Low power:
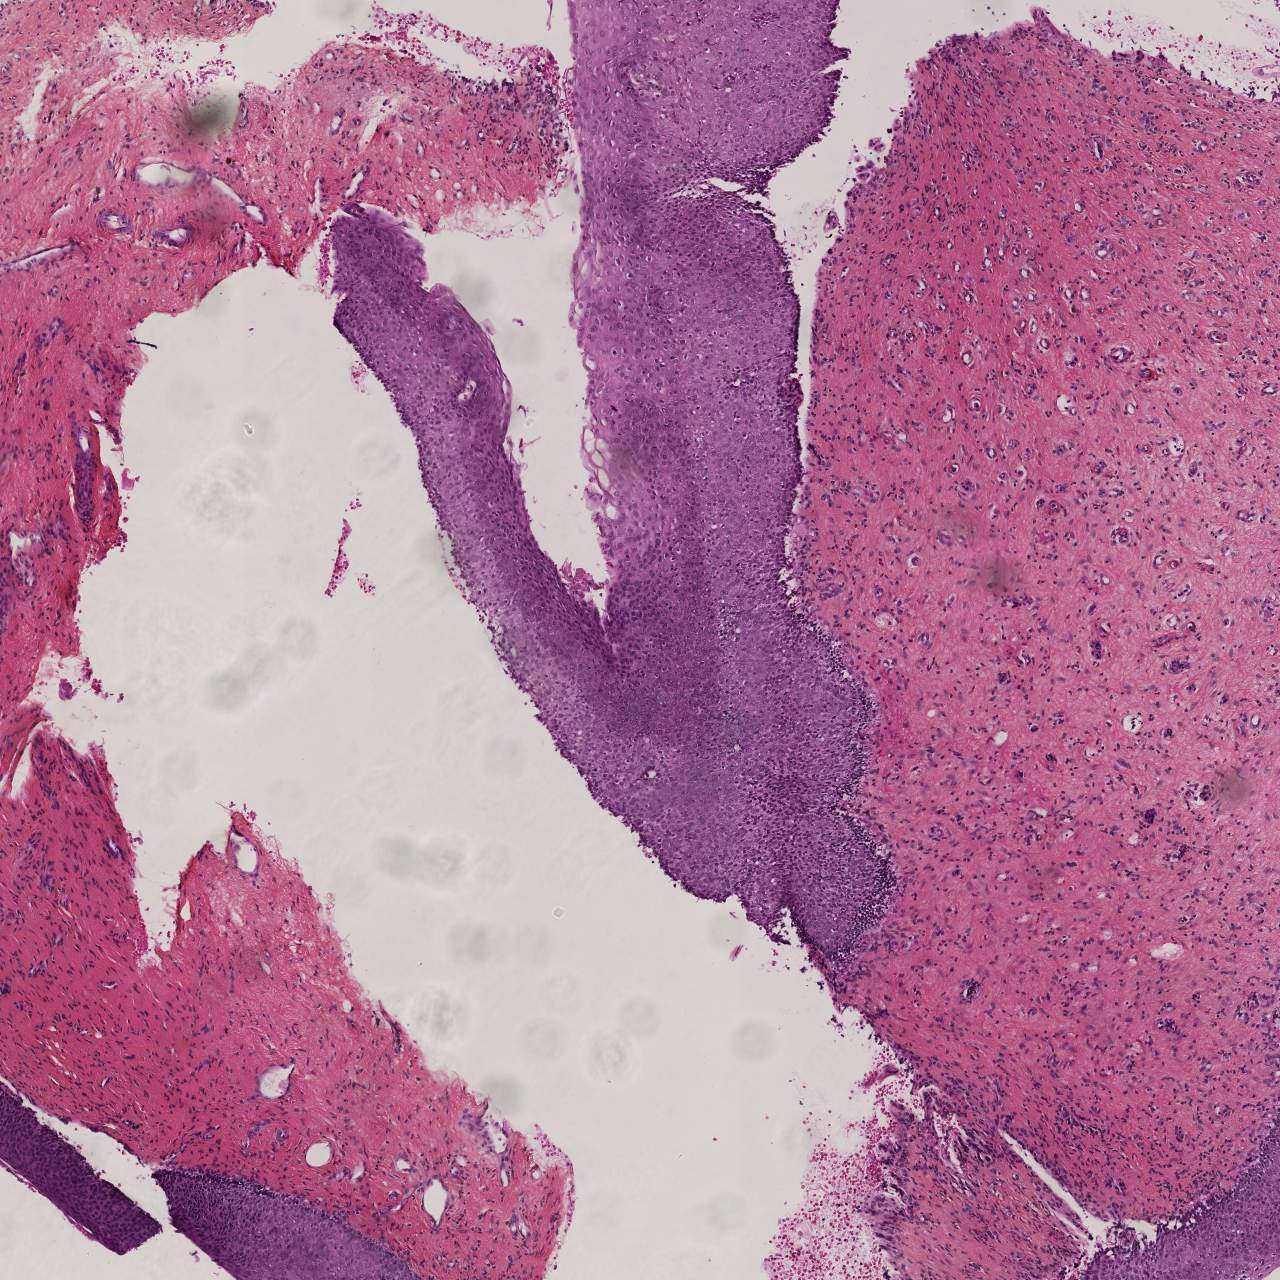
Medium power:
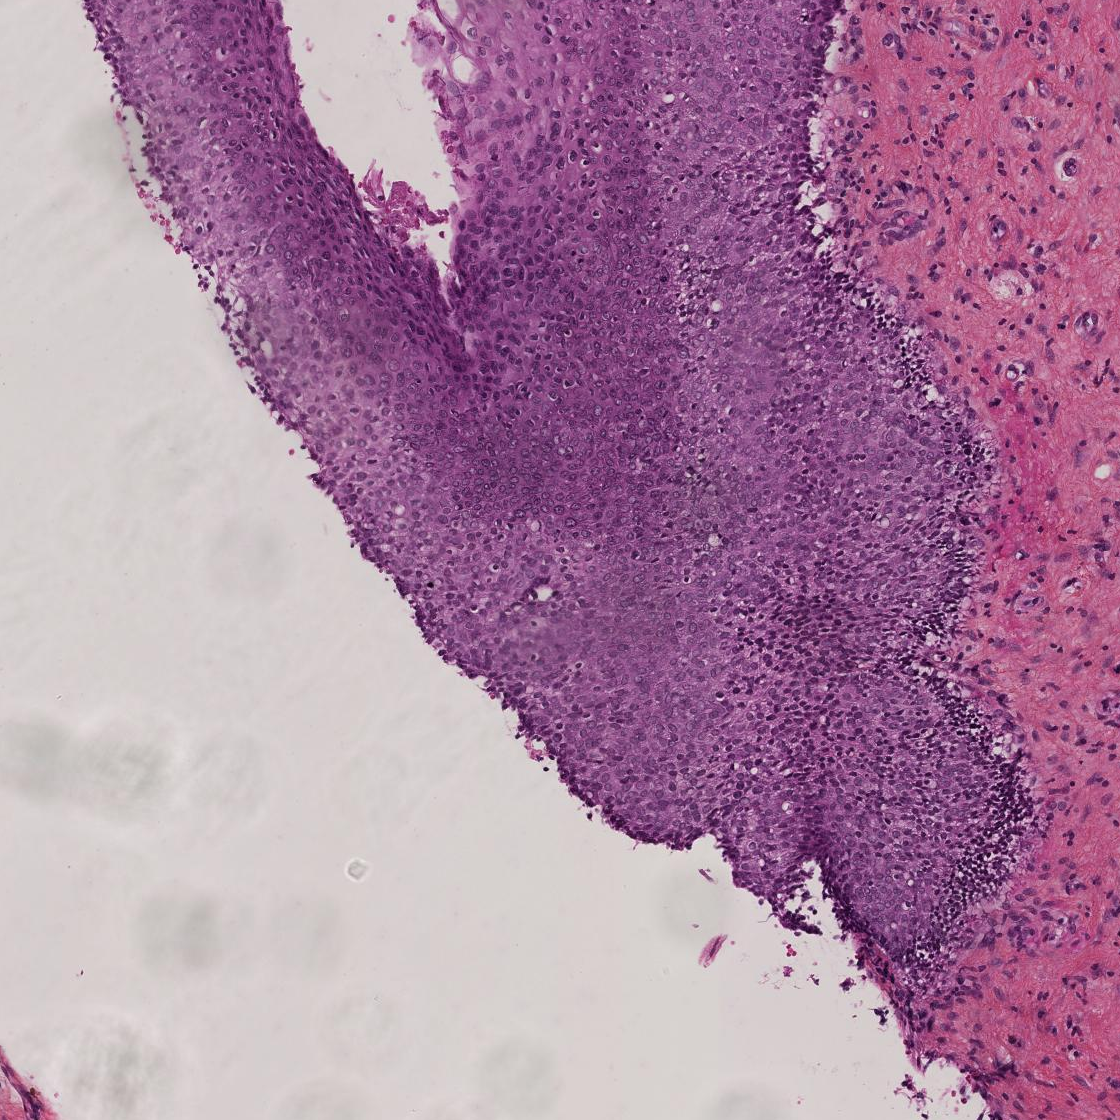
Cervical biopsy.
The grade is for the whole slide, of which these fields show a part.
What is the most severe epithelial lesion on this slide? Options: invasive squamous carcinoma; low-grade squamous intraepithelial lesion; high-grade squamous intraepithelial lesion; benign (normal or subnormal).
High-grade squamous intraepithelial lesion.